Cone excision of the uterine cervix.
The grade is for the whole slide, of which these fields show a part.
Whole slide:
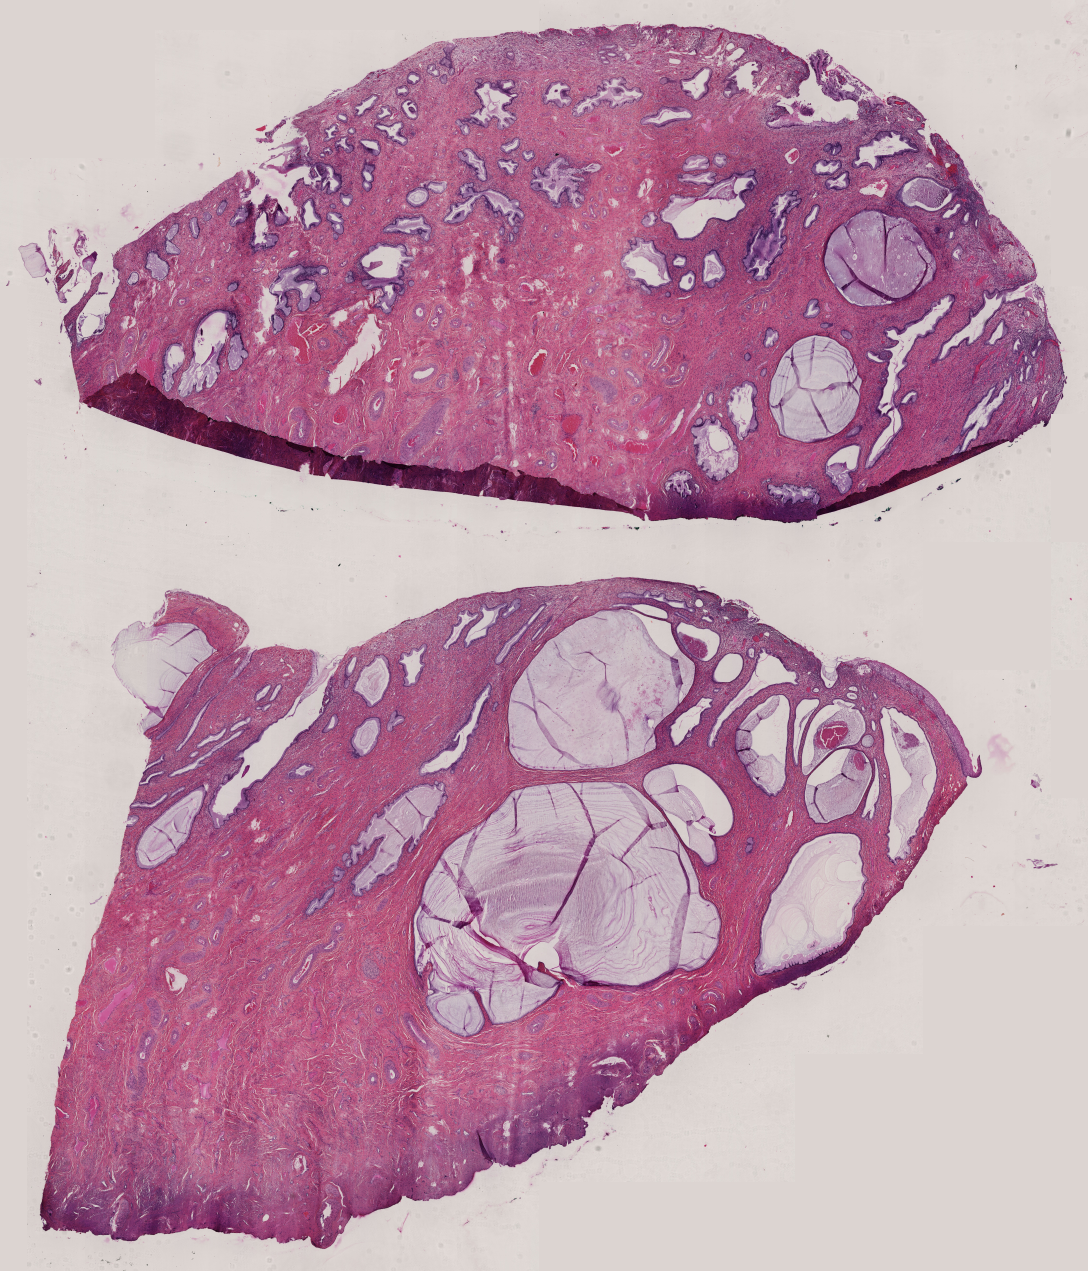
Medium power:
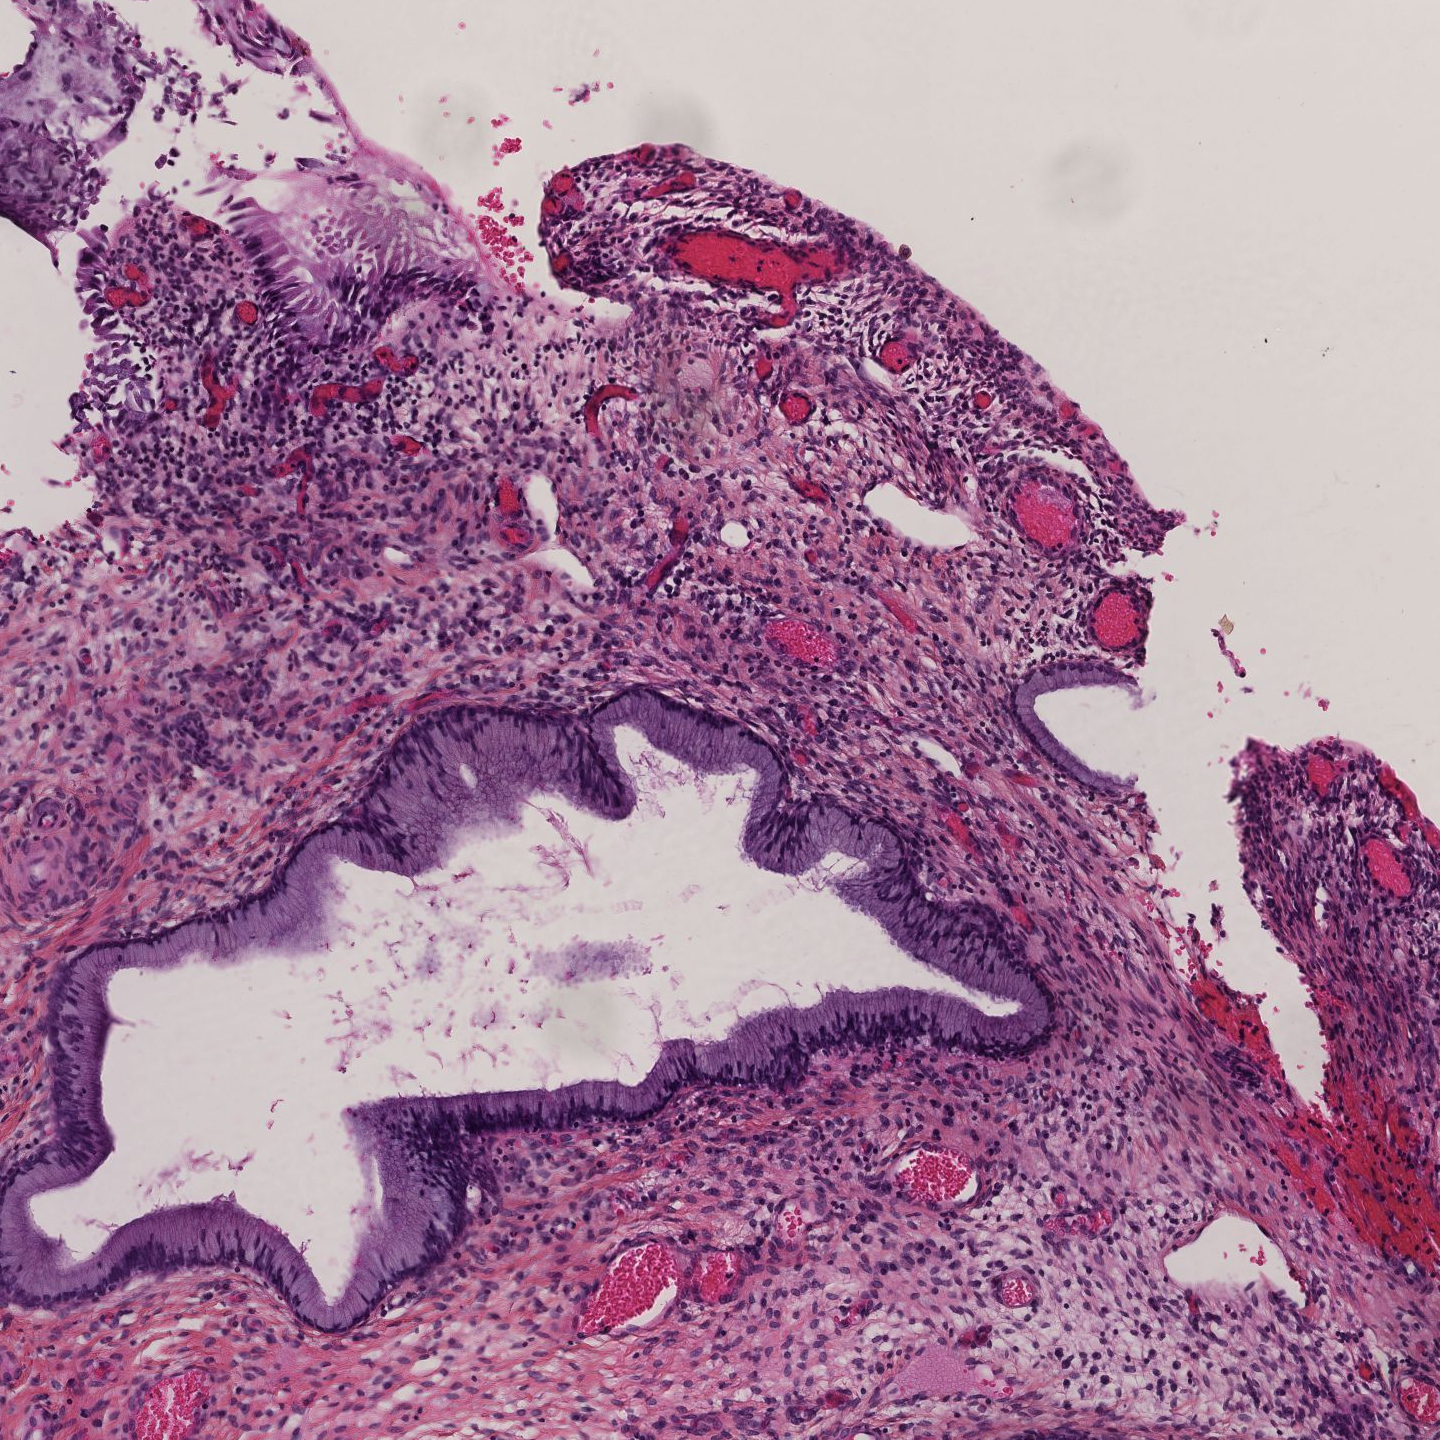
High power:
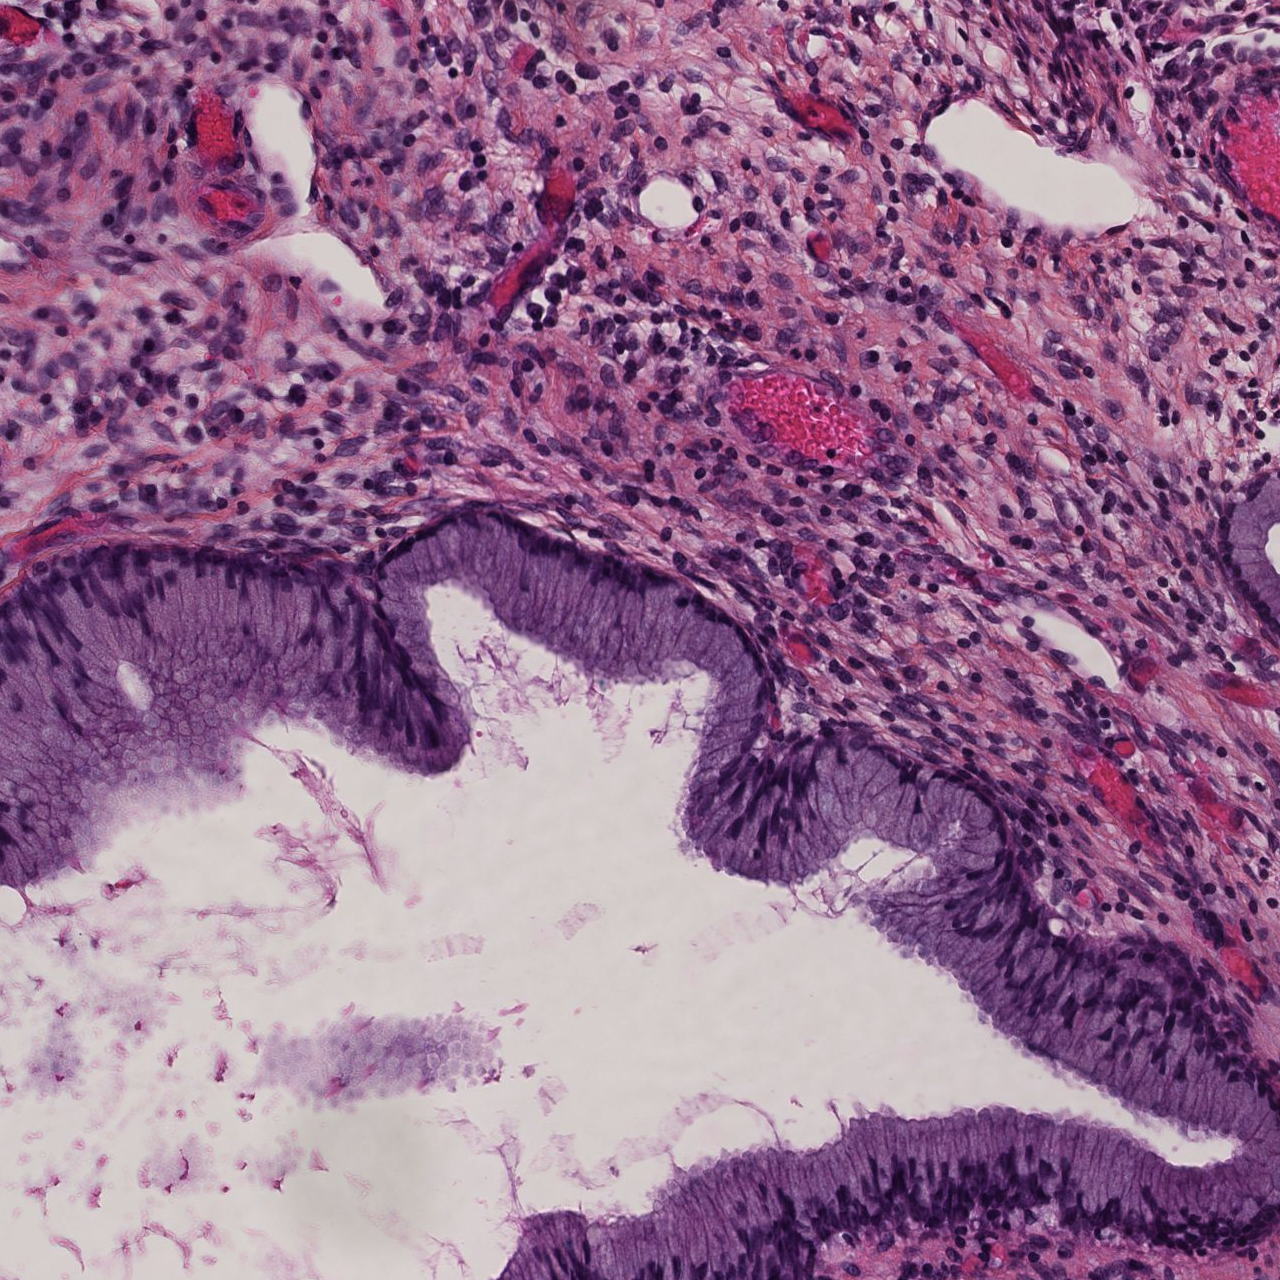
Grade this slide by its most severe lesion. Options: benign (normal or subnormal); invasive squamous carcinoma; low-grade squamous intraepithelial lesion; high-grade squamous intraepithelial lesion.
Benign (normal or subnormal).